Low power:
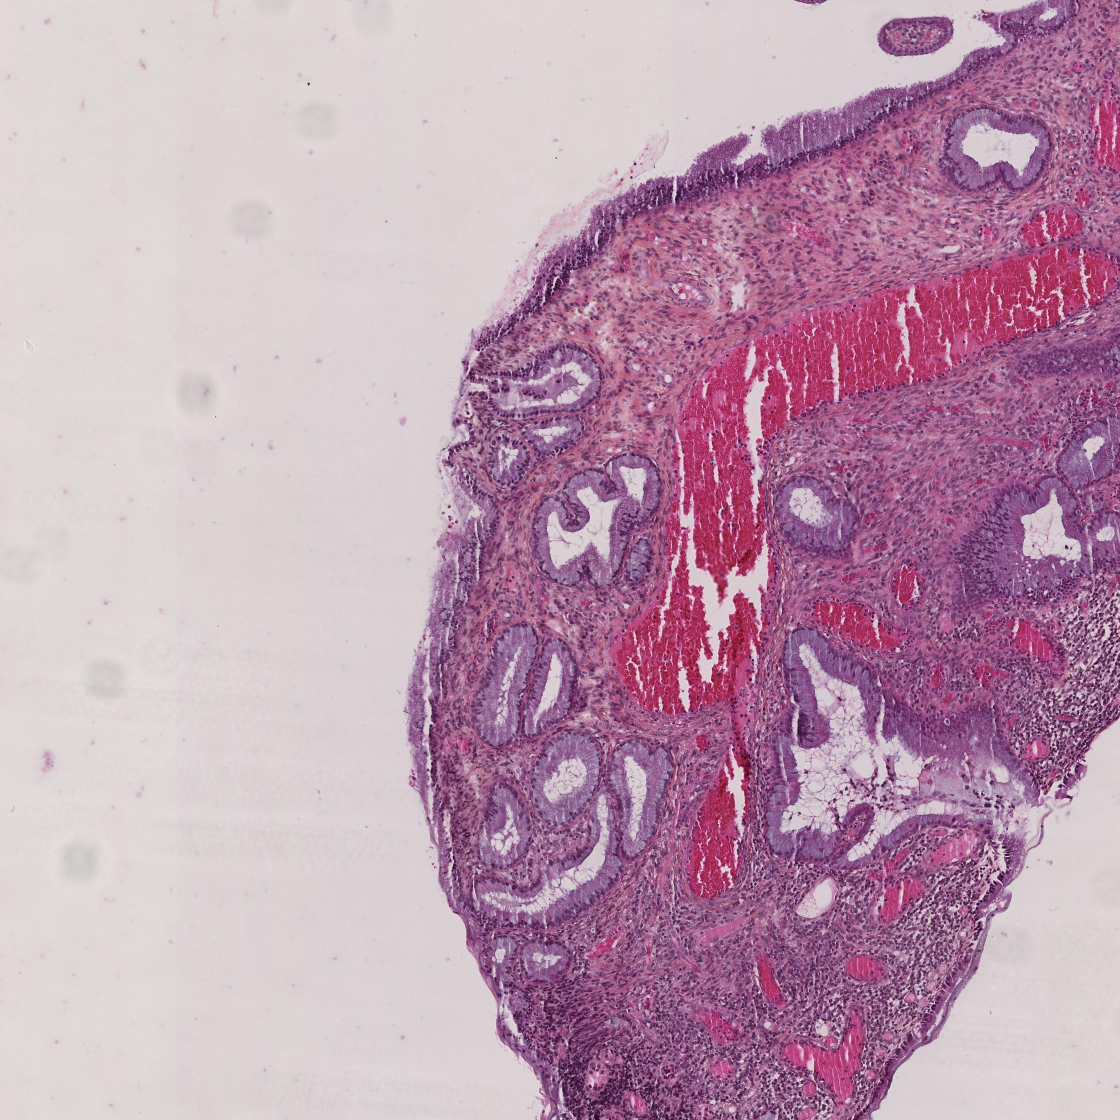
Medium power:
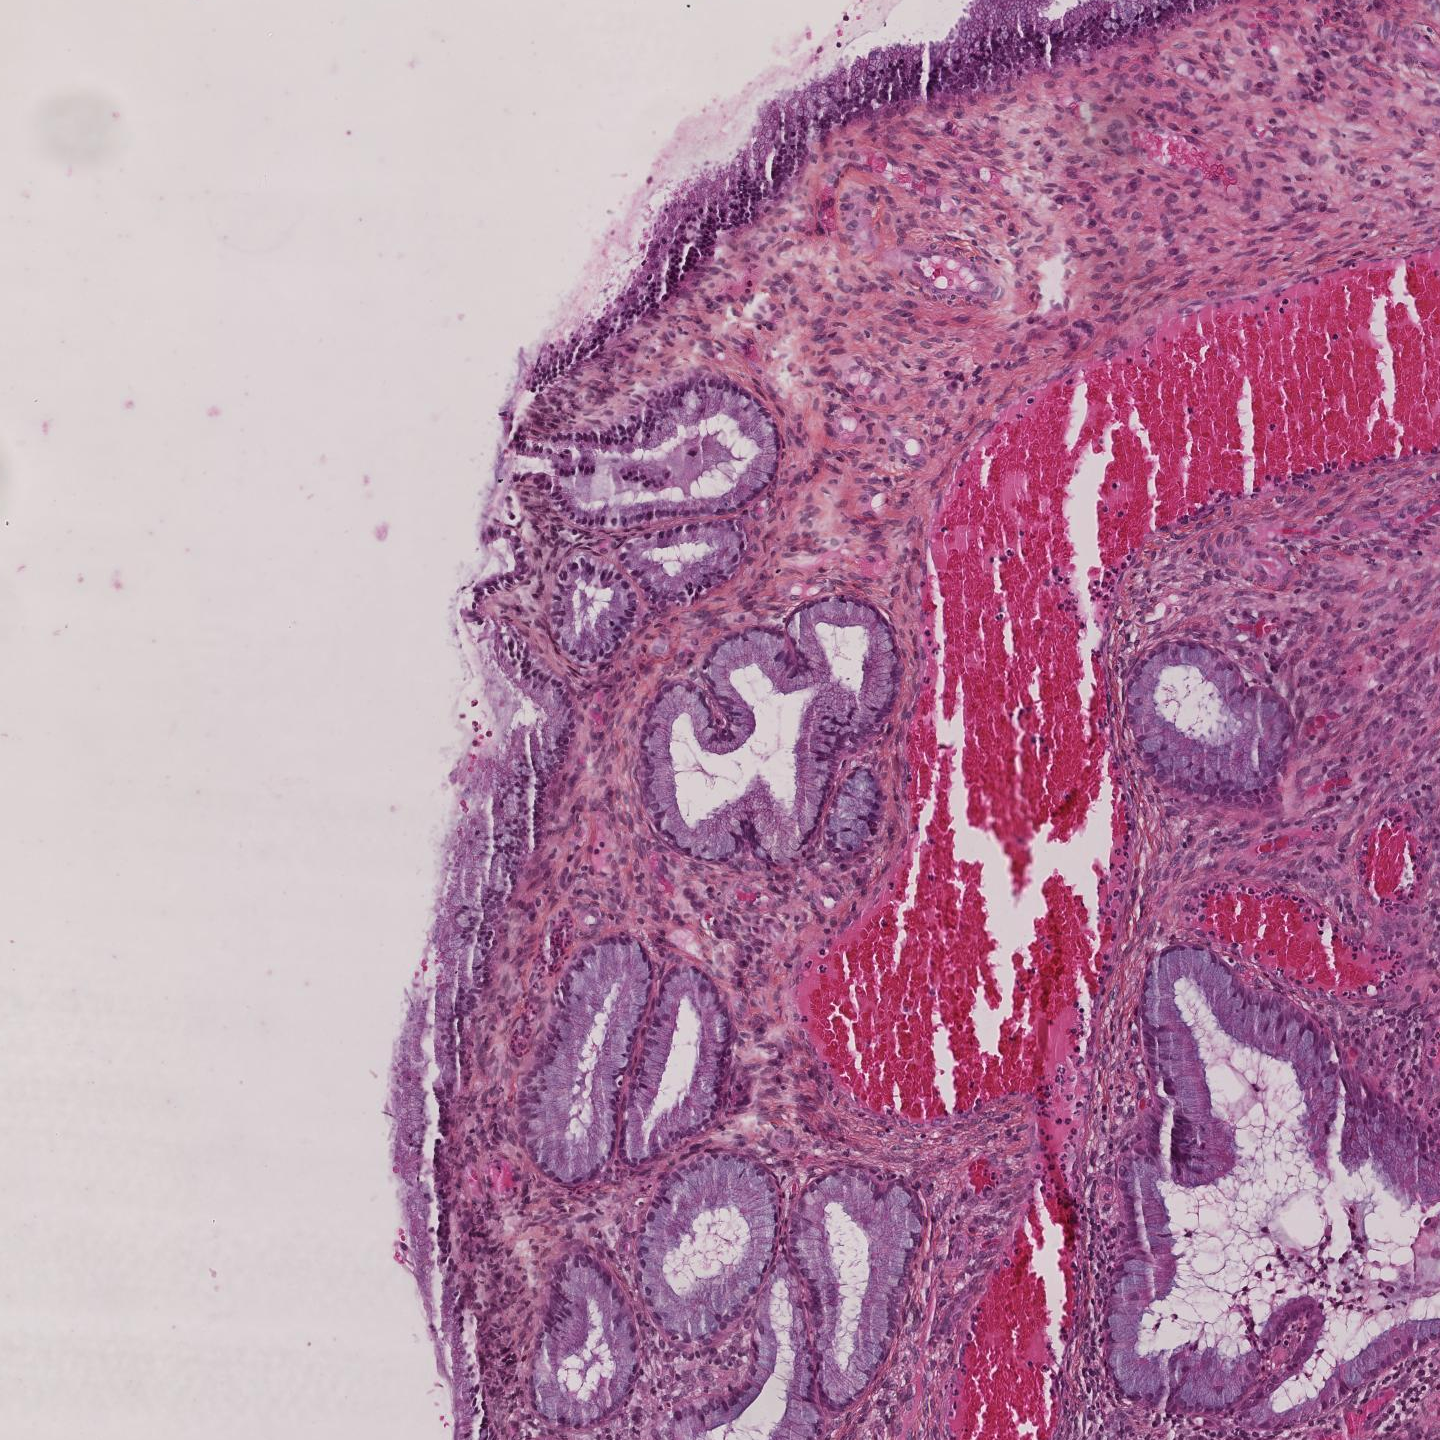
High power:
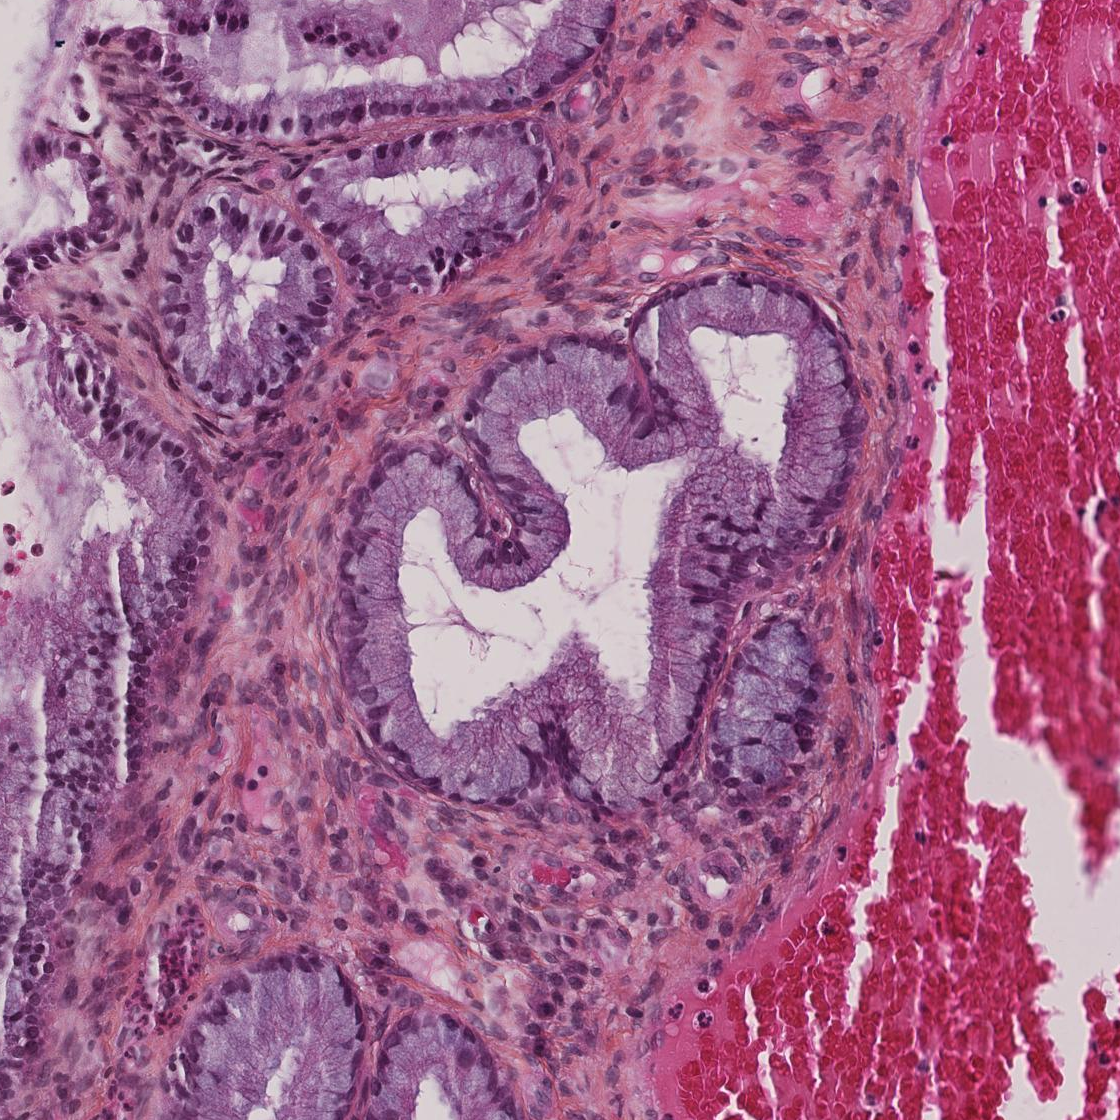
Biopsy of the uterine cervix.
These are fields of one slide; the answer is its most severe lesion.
Slide grade: benign (normal or subnormal).